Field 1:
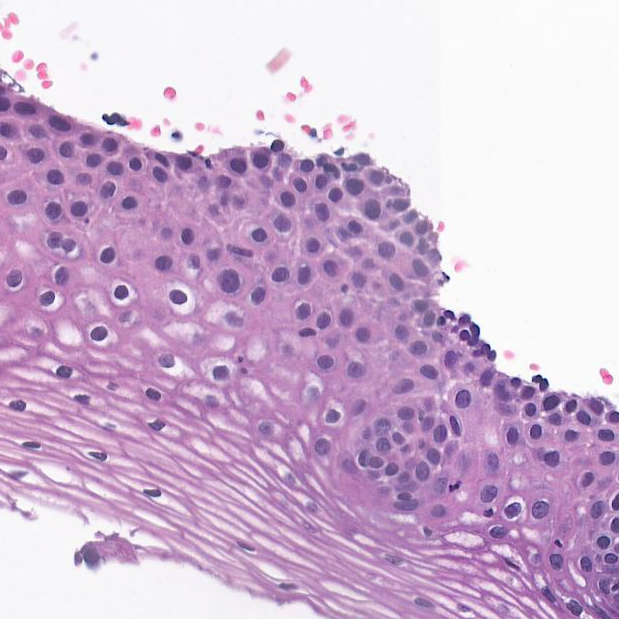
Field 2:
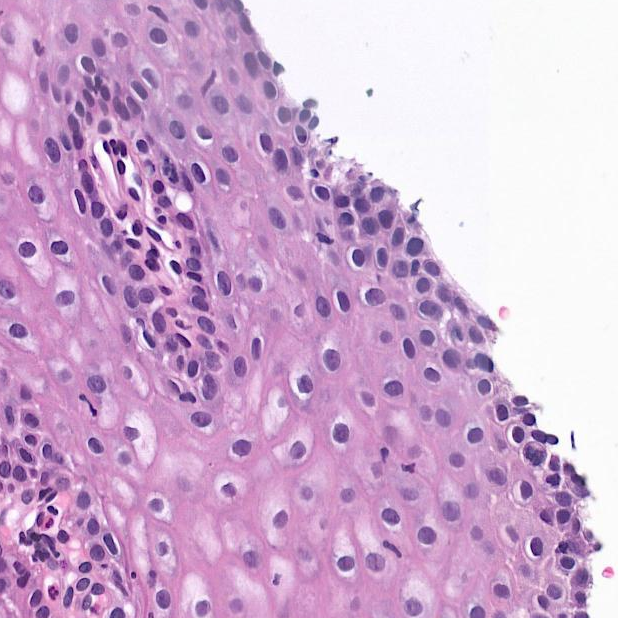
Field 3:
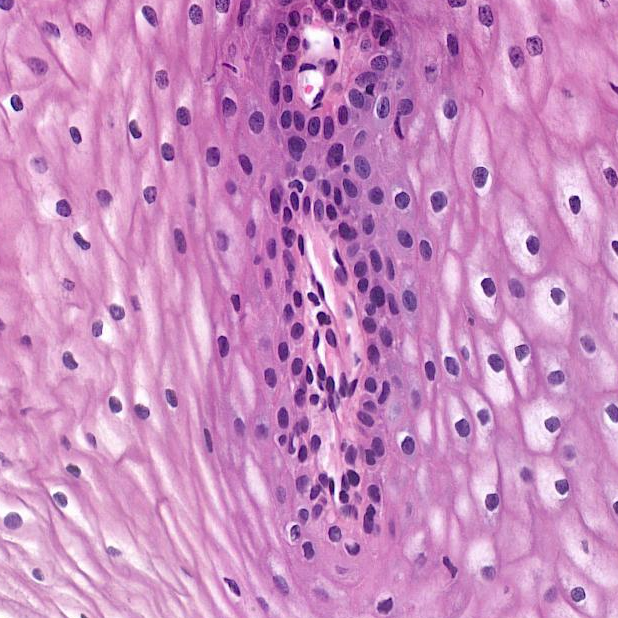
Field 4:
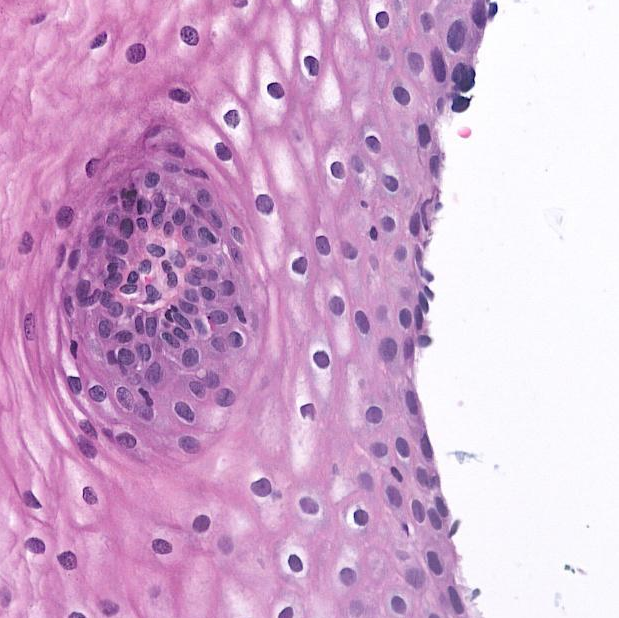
Biopsy of the uterine cervix.
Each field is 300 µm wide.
Field 1: benign (normal or subnormal).
Field 2: benign (normal or subnormal).
Field 3: benign (normal or subnormal).
Field 4: benign (normal or subnormal).